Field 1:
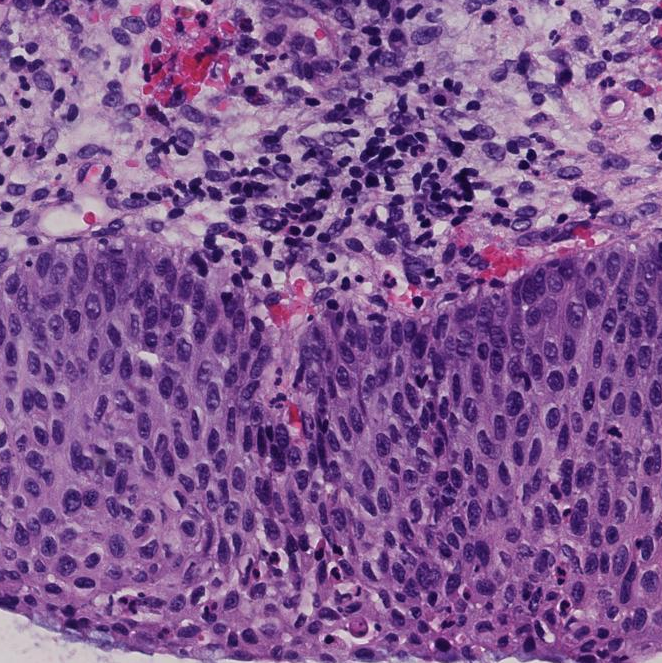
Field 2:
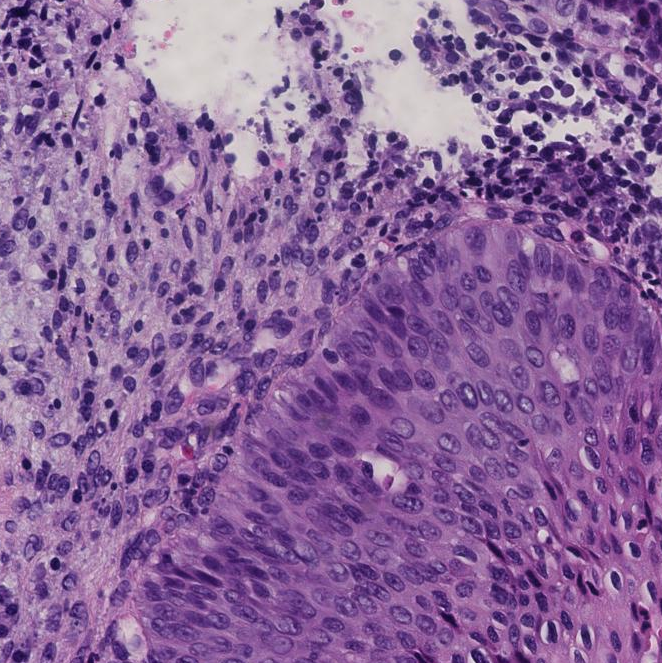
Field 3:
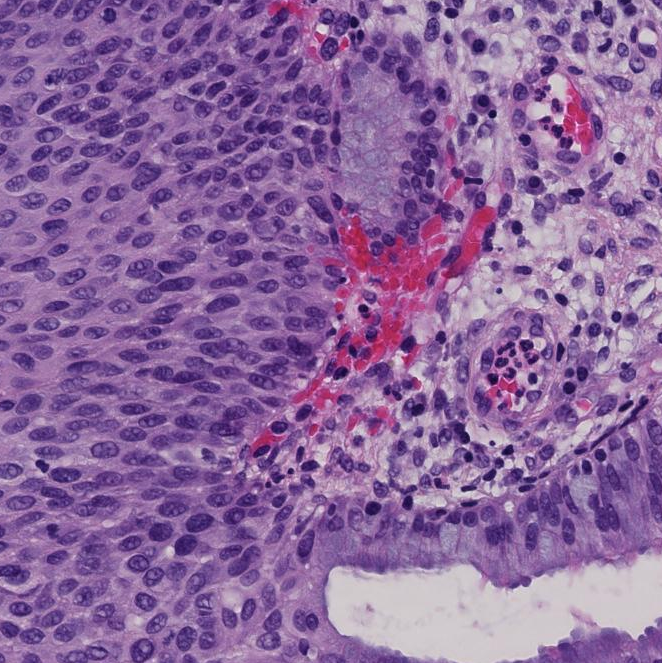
Biopsy of the uterine cervix.
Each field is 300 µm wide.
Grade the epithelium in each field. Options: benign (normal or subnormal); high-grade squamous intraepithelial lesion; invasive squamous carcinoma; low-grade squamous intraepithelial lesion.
Field 1: high-grade squamous intraepithelial lesion.
Field 2: high-grade squamous intraepithelial lesion.
Field 3: high-grade squamous intraepithelial lesion.